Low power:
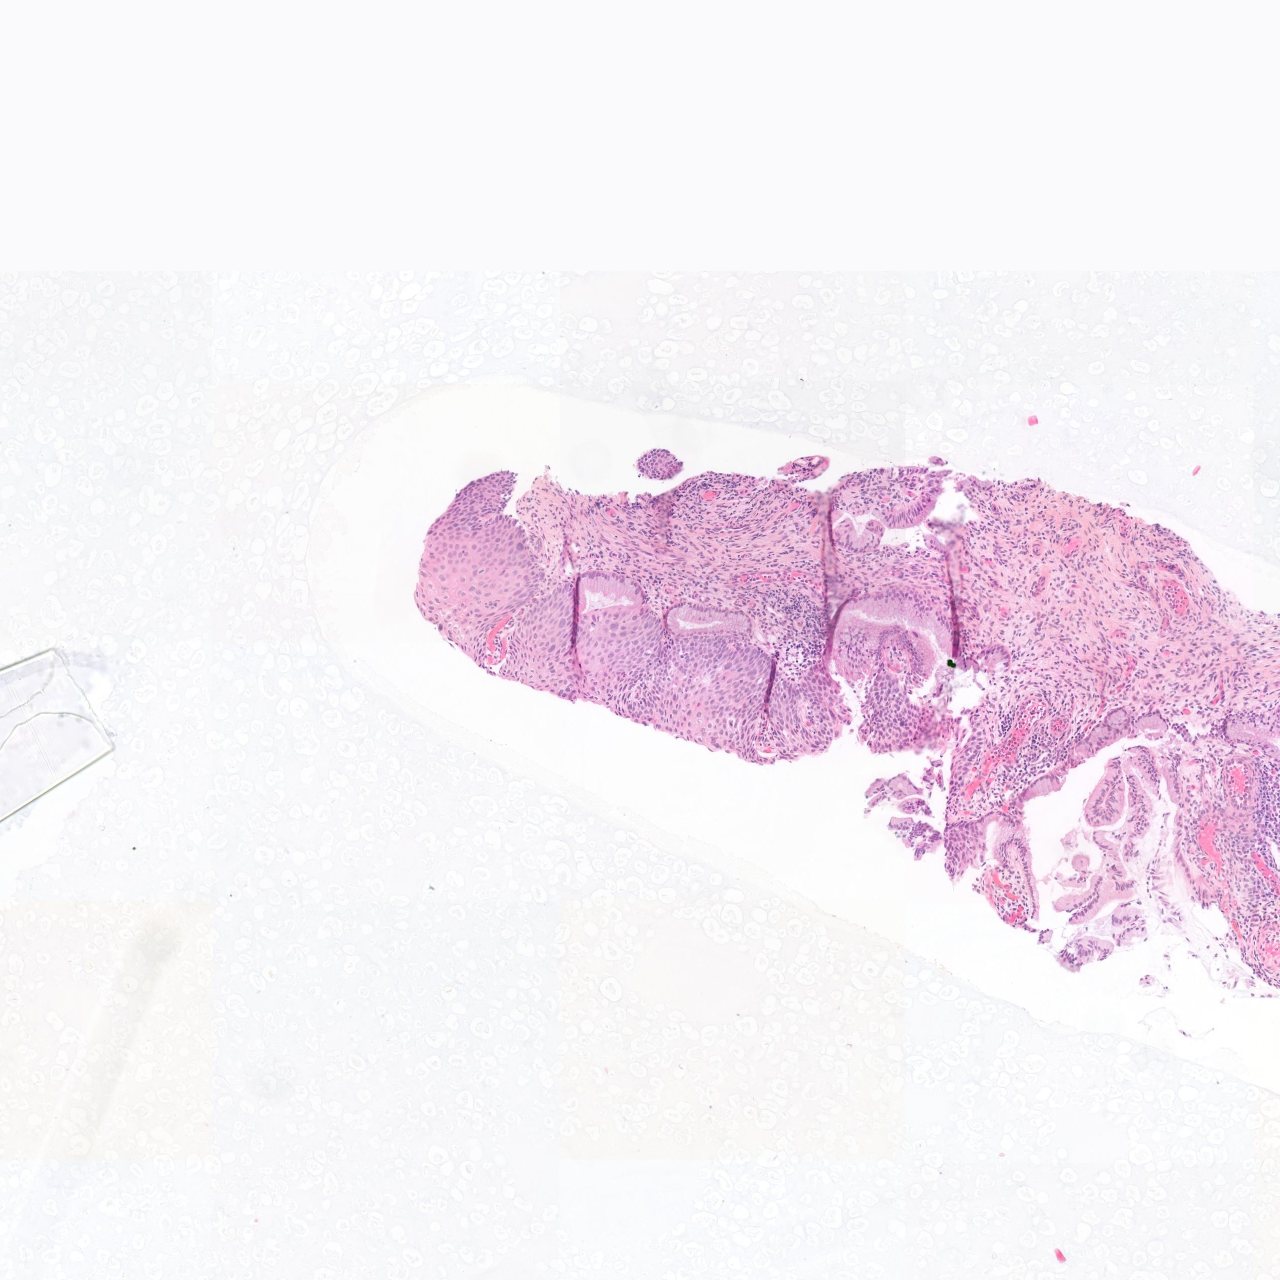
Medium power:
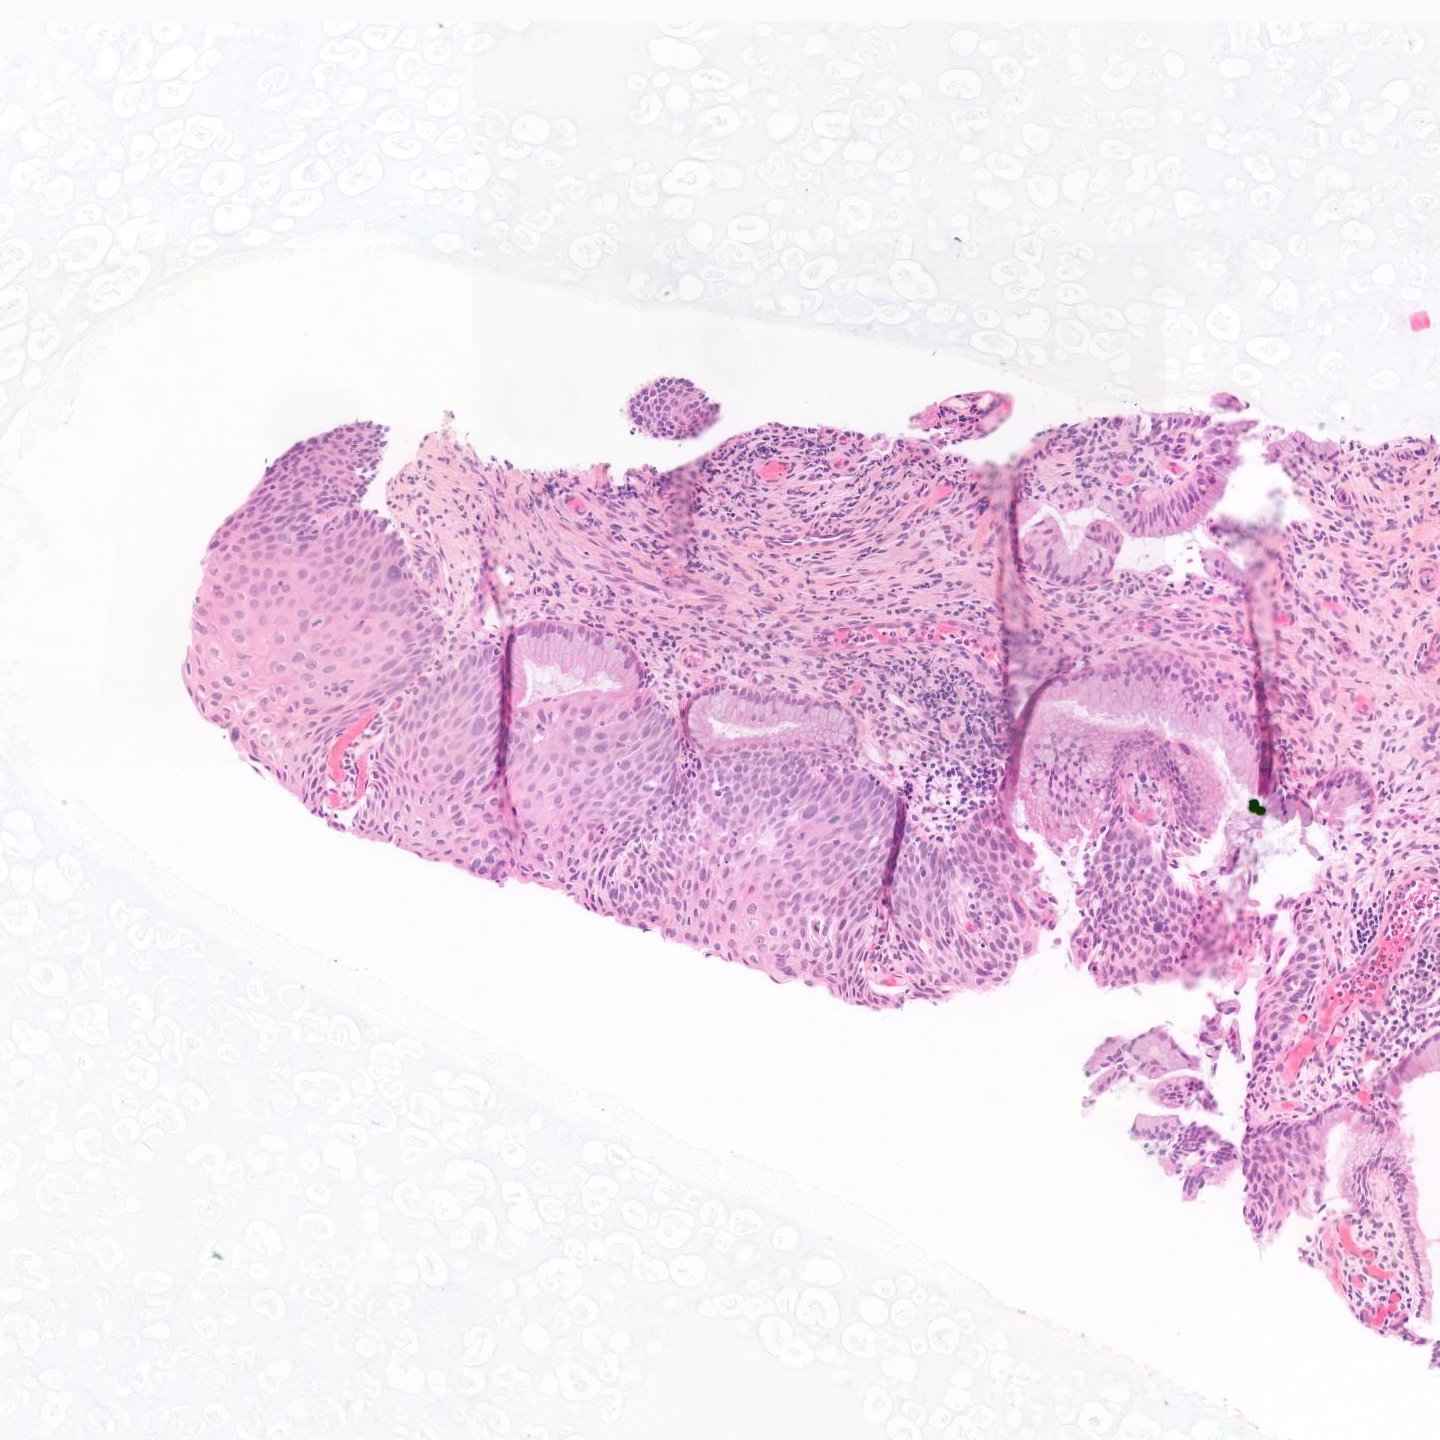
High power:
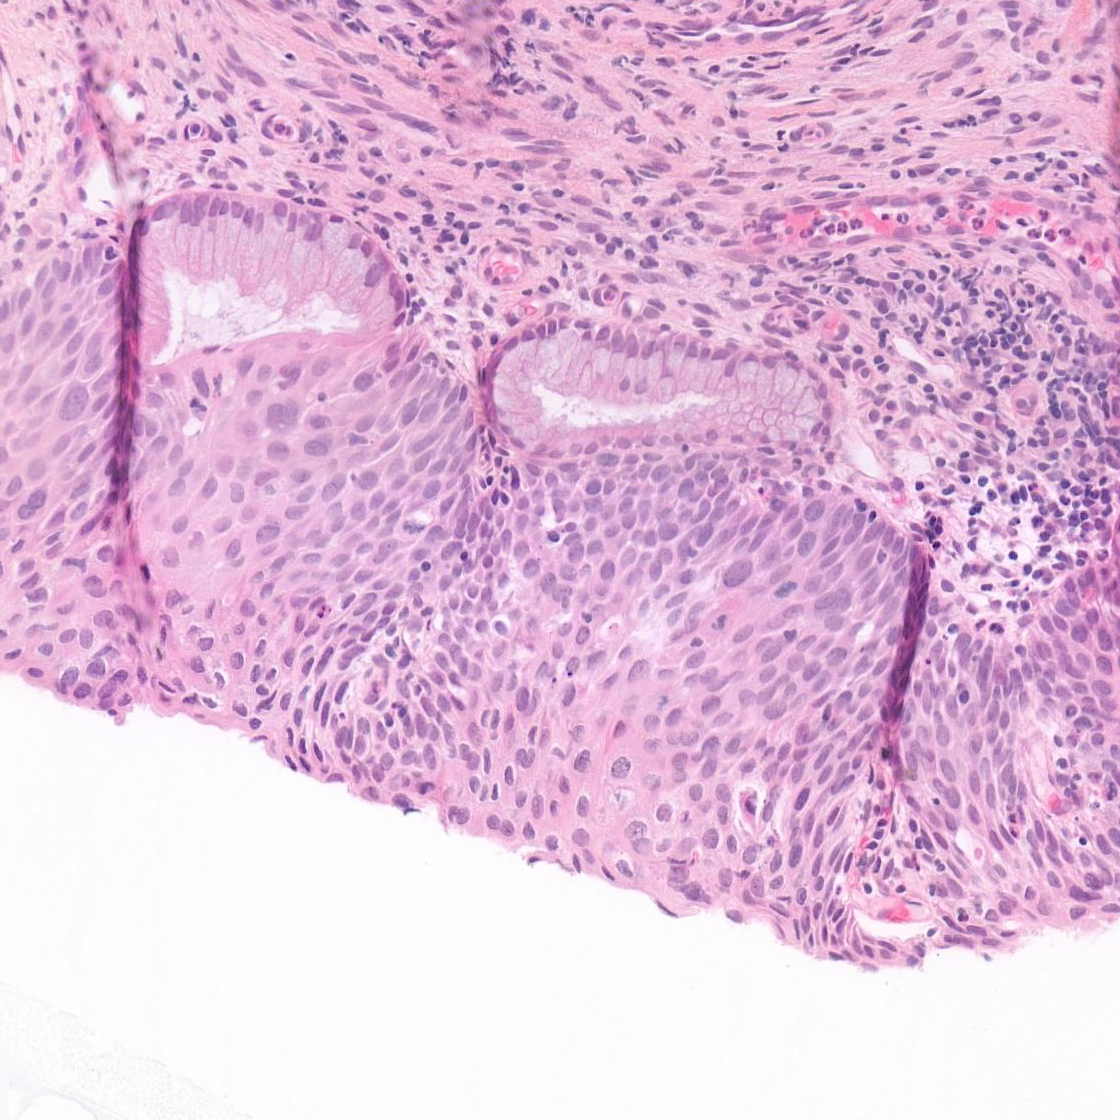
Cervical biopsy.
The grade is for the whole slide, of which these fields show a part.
HSIL (high-grade squamous intraepithelial lesion).